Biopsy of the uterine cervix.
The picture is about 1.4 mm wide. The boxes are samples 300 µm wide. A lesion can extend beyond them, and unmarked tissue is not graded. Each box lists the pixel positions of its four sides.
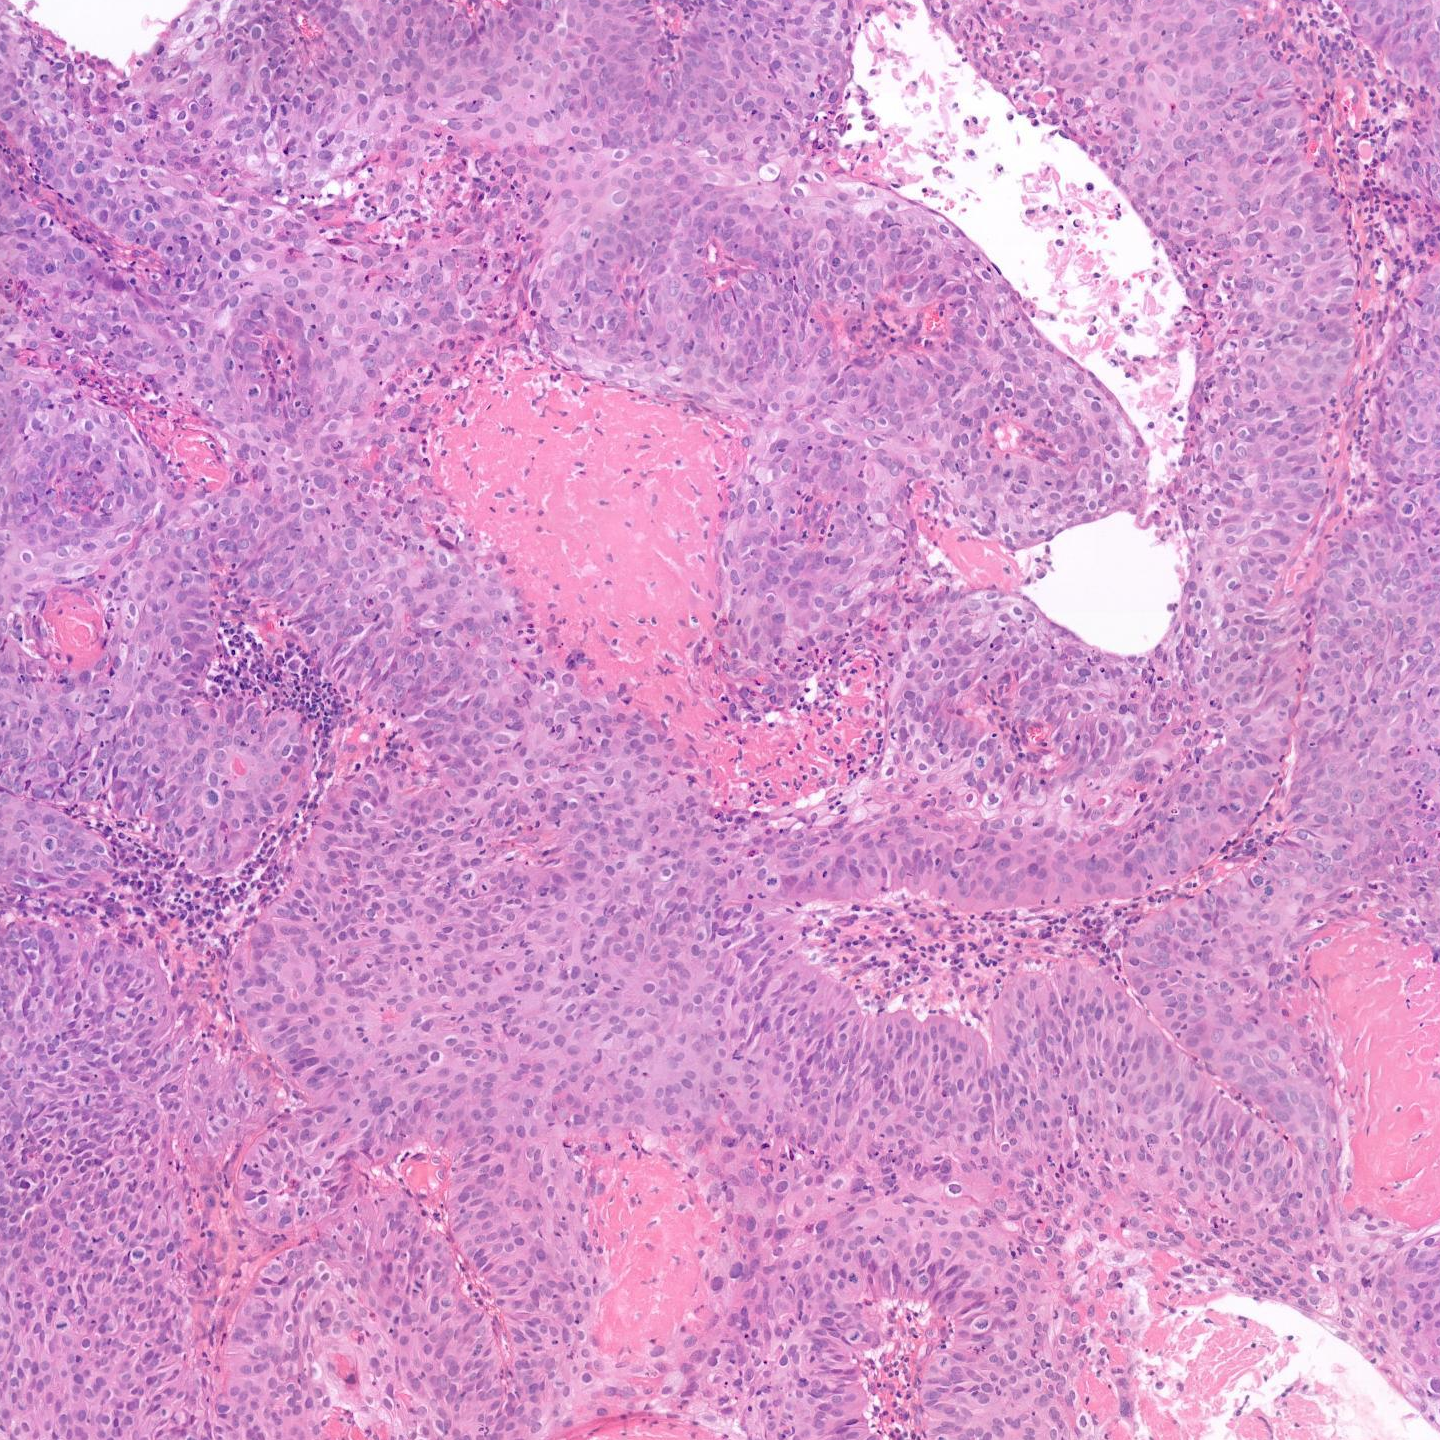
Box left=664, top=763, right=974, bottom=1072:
Invasive cancer (squamous carcinoma).